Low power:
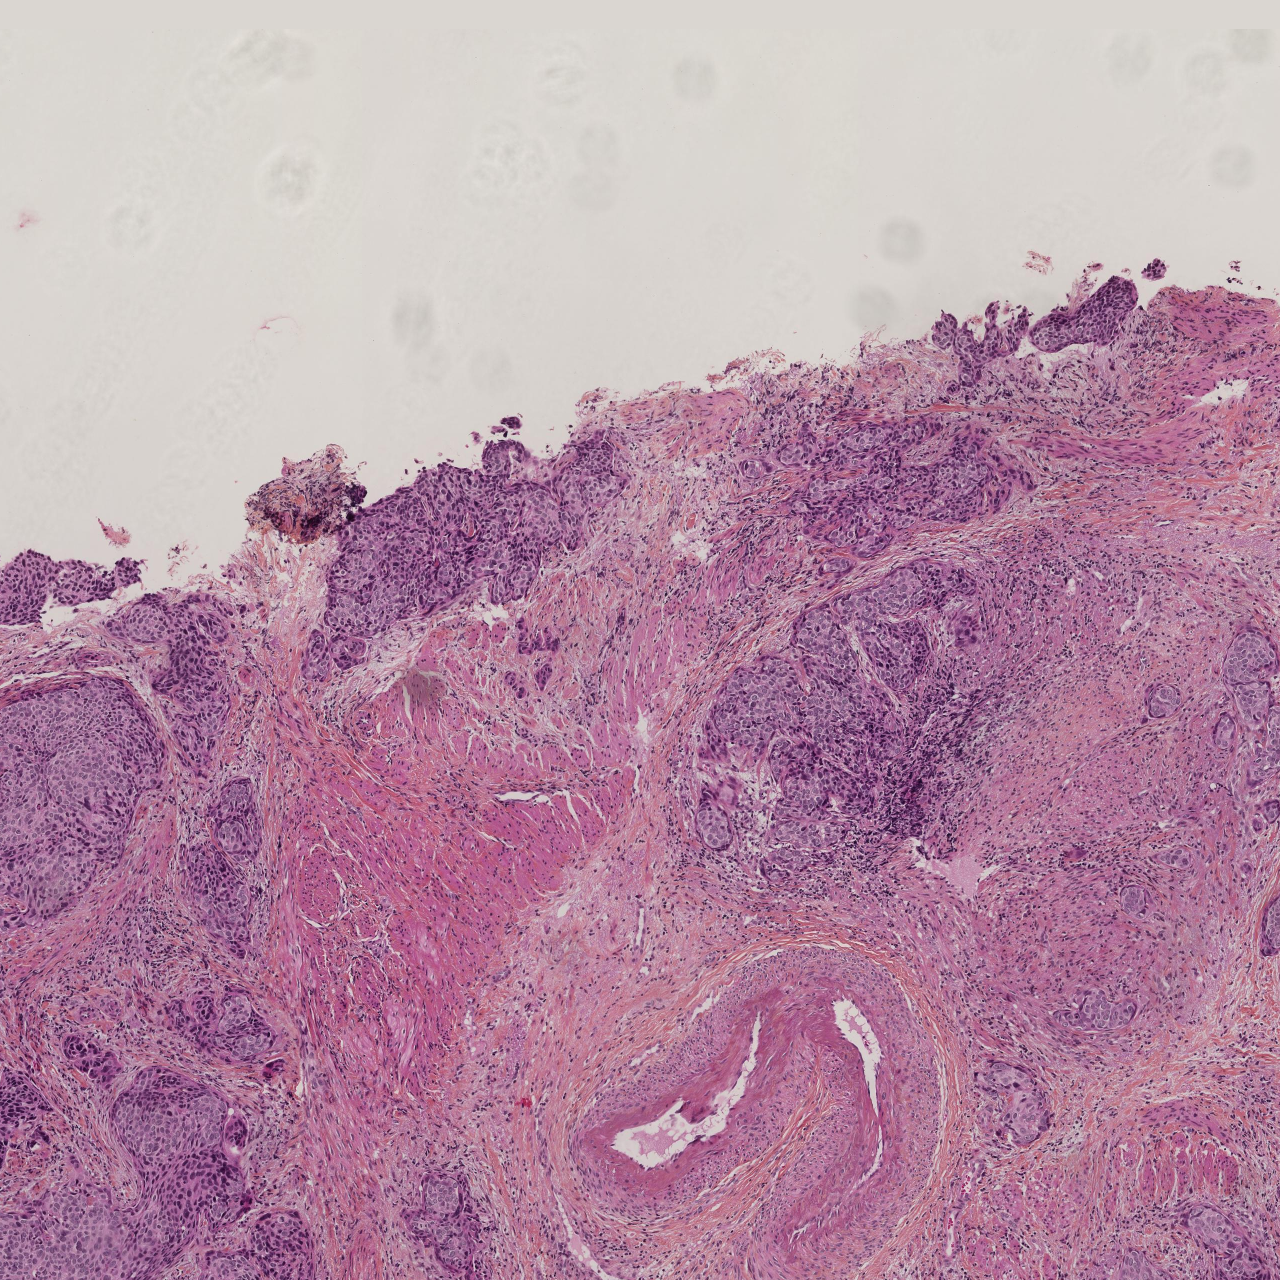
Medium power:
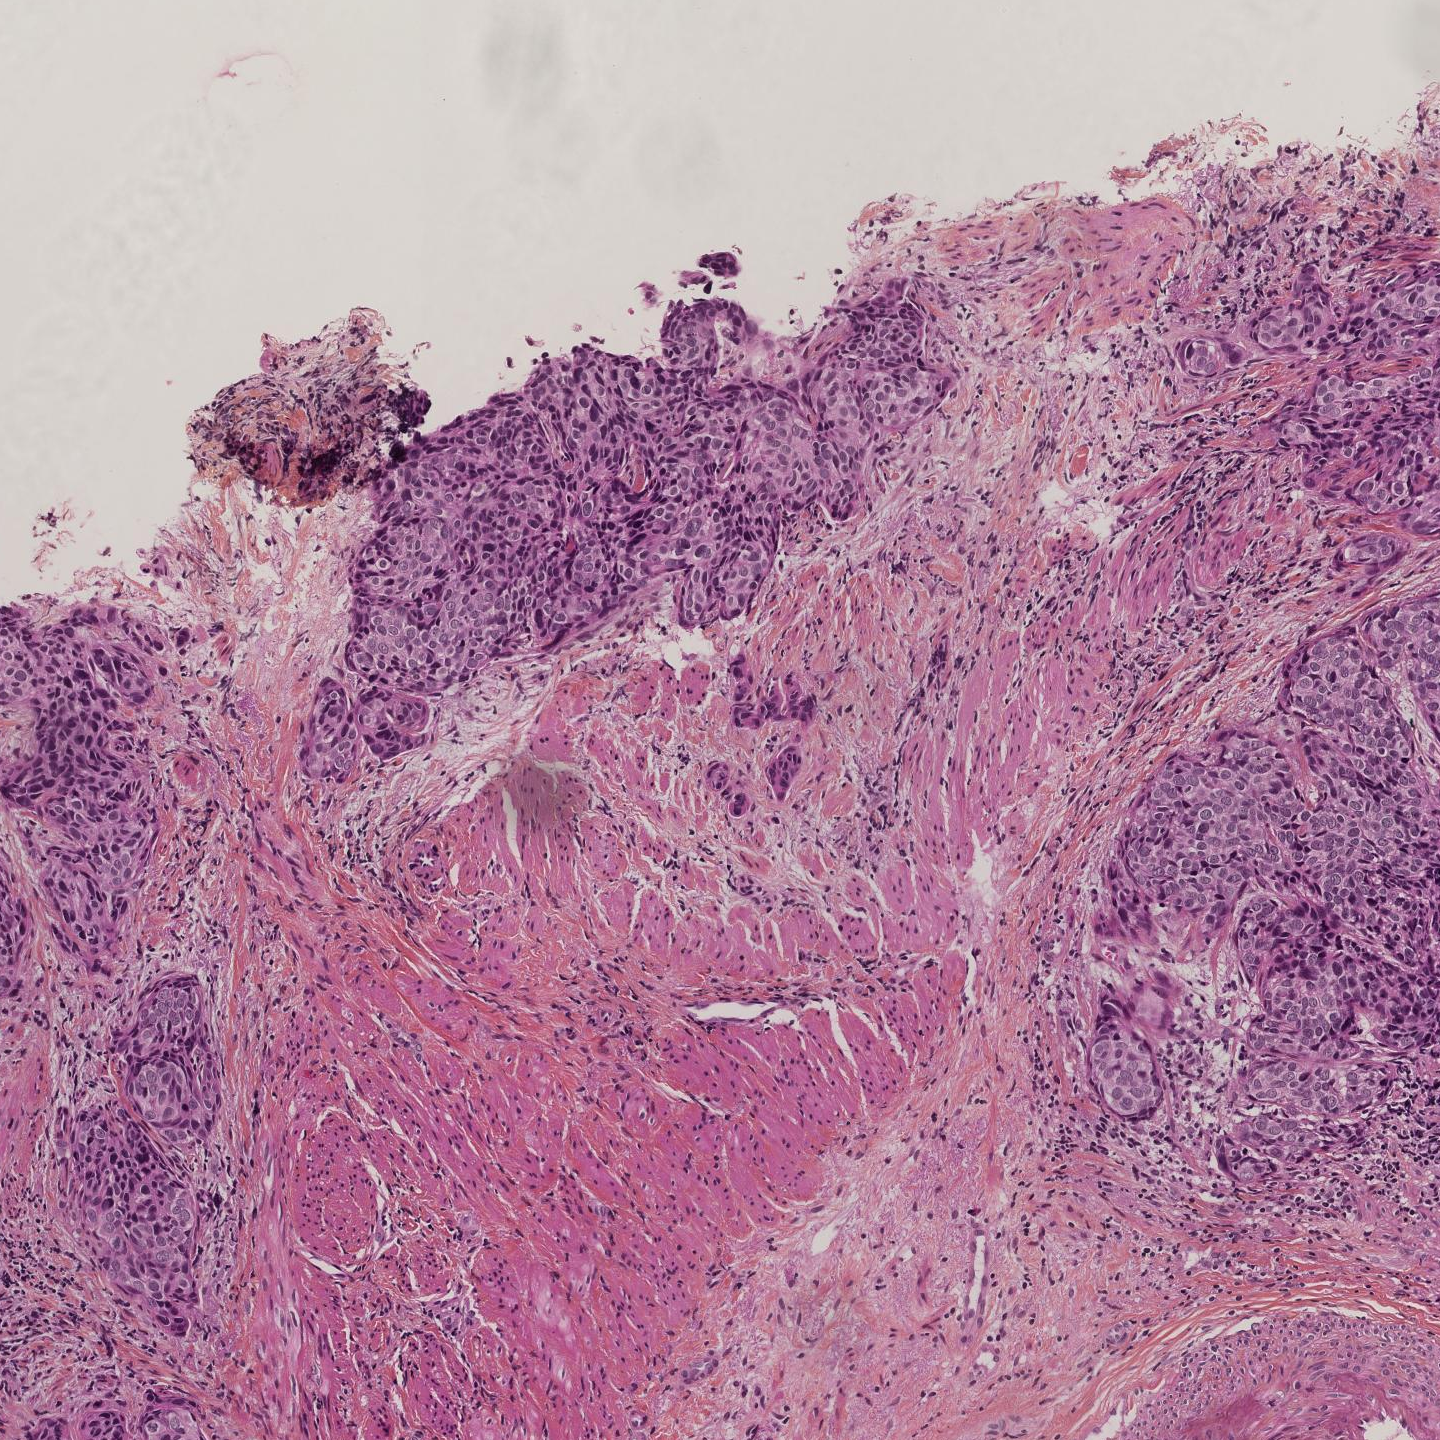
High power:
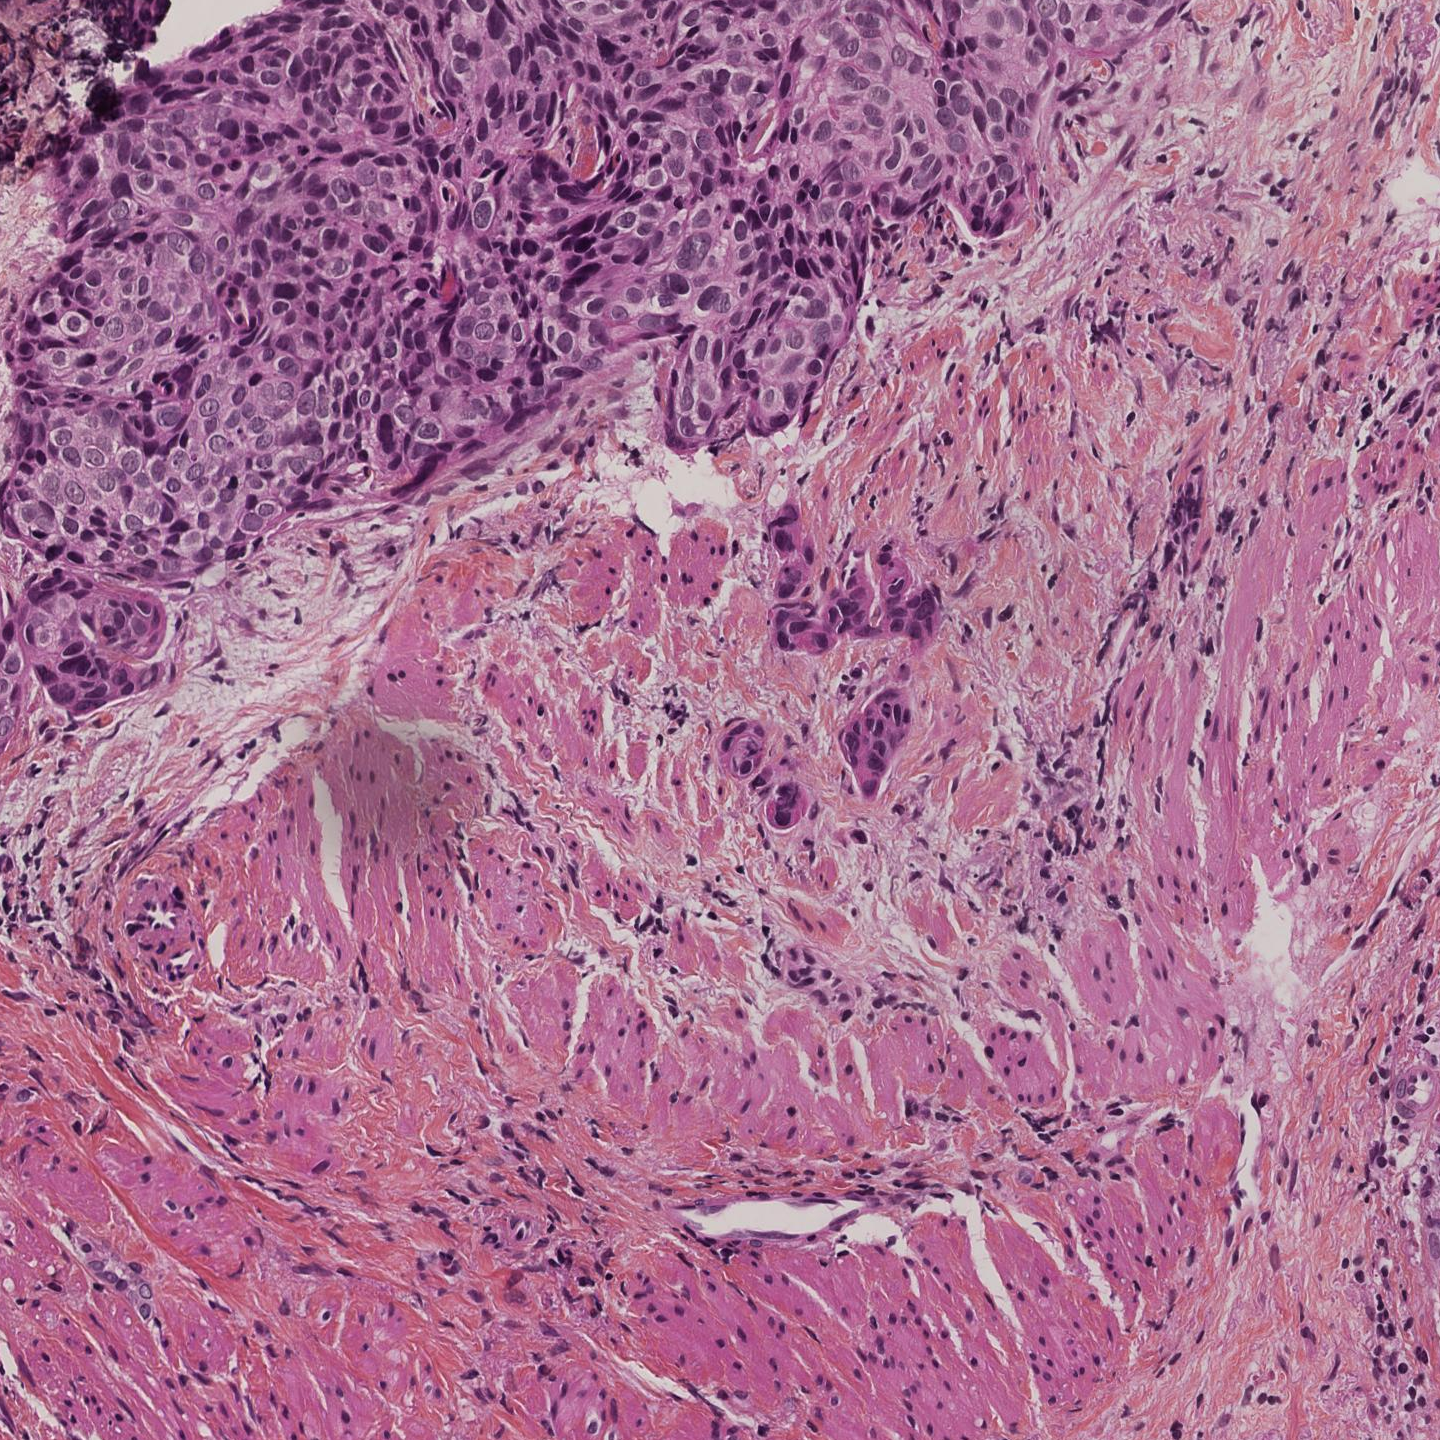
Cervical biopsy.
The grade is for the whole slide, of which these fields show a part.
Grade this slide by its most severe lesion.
Most severe finding on the slide: invasive cancer (squamous carcinoma).